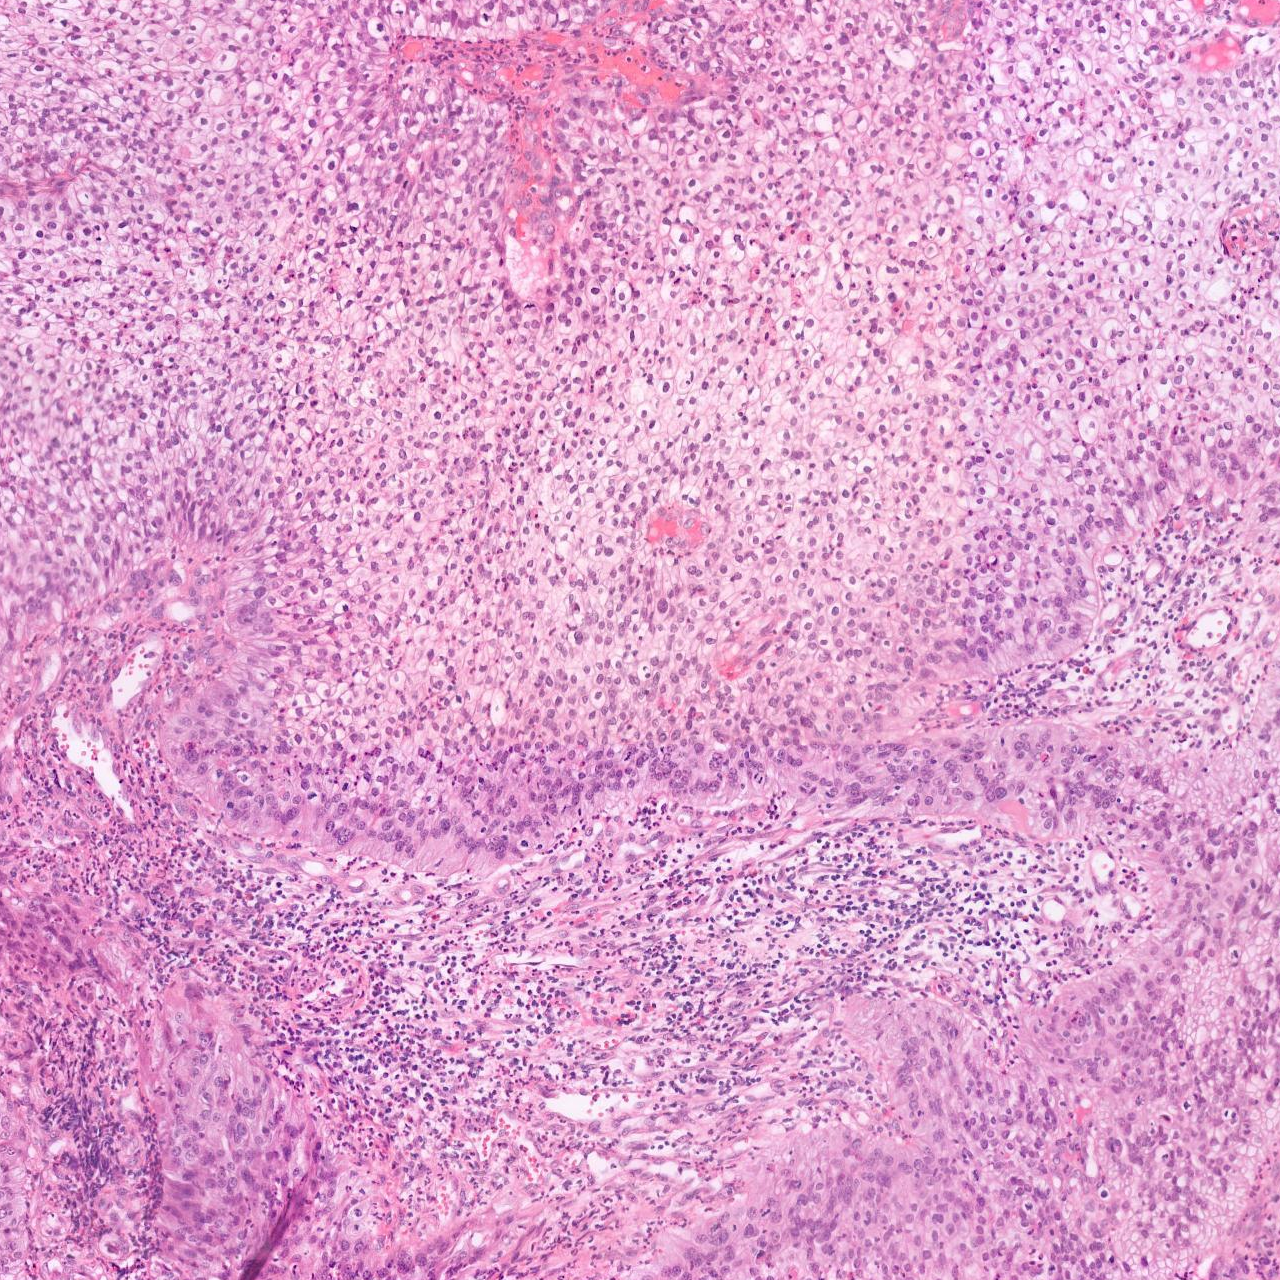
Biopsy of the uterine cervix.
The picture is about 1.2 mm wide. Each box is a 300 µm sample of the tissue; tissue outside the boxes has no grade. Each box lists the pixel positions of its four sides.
Invasive squamous carcinoma: left=851, top=614, right=1161, bottom=923